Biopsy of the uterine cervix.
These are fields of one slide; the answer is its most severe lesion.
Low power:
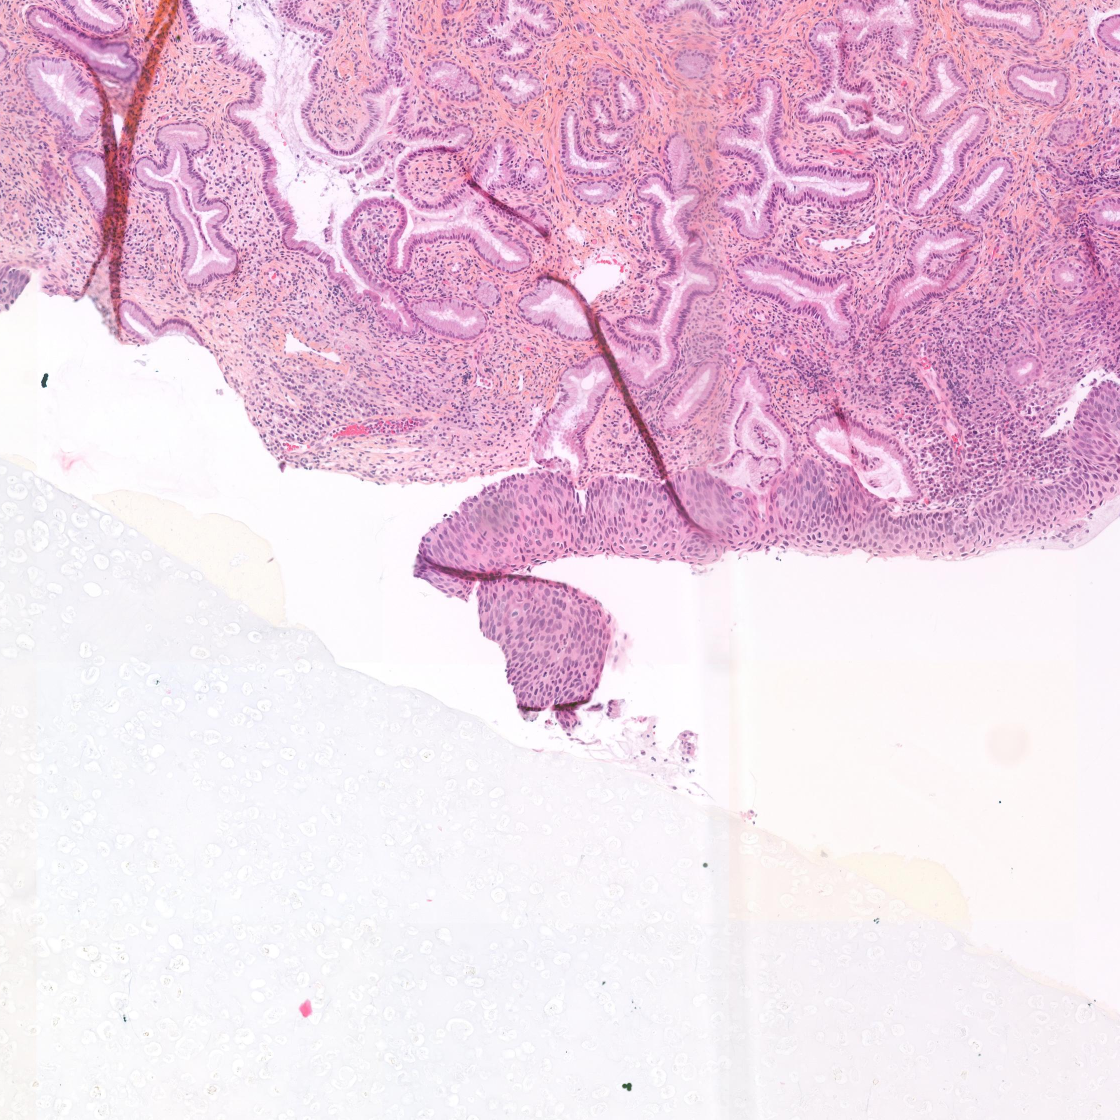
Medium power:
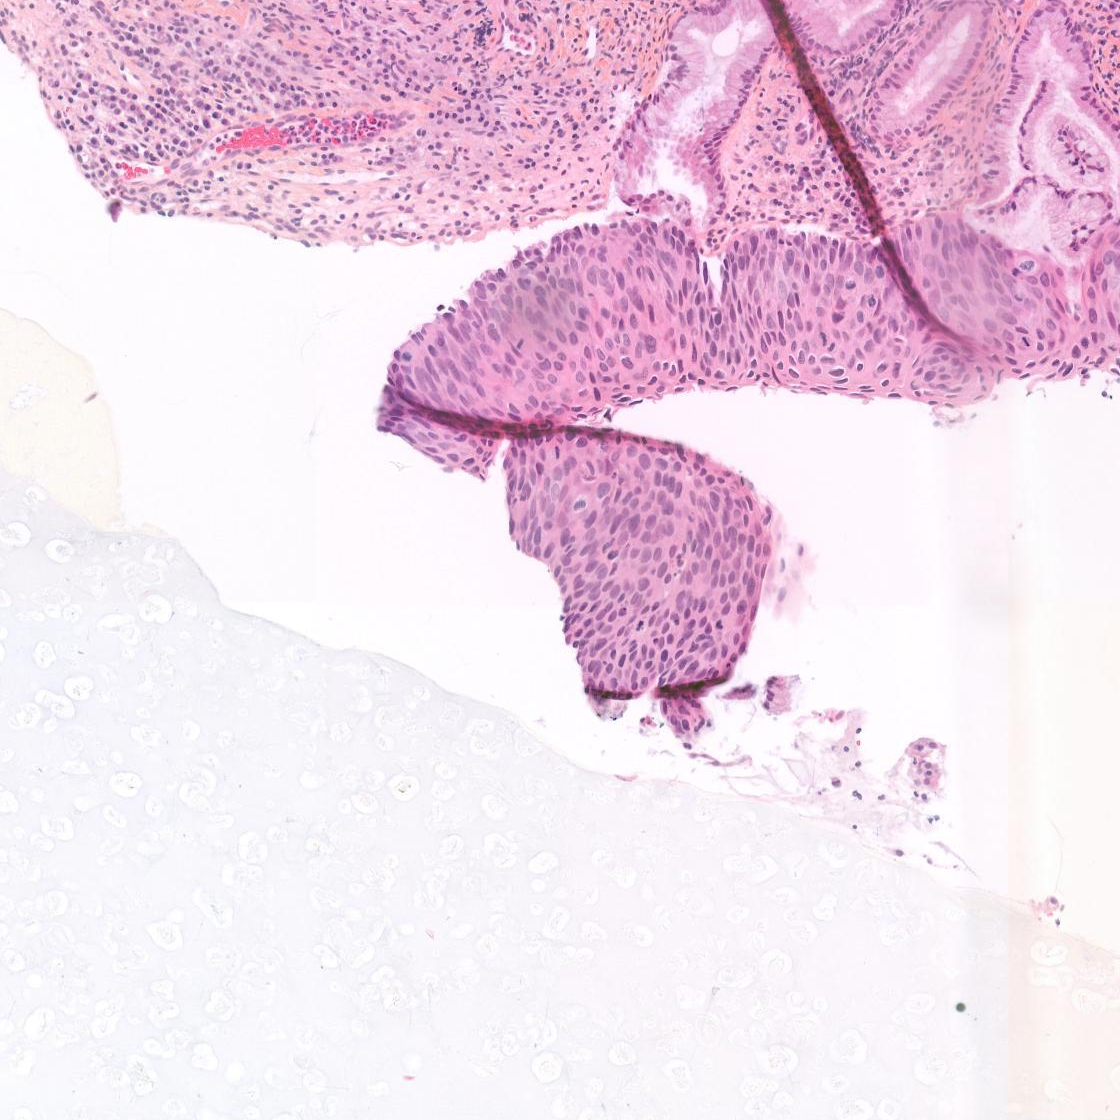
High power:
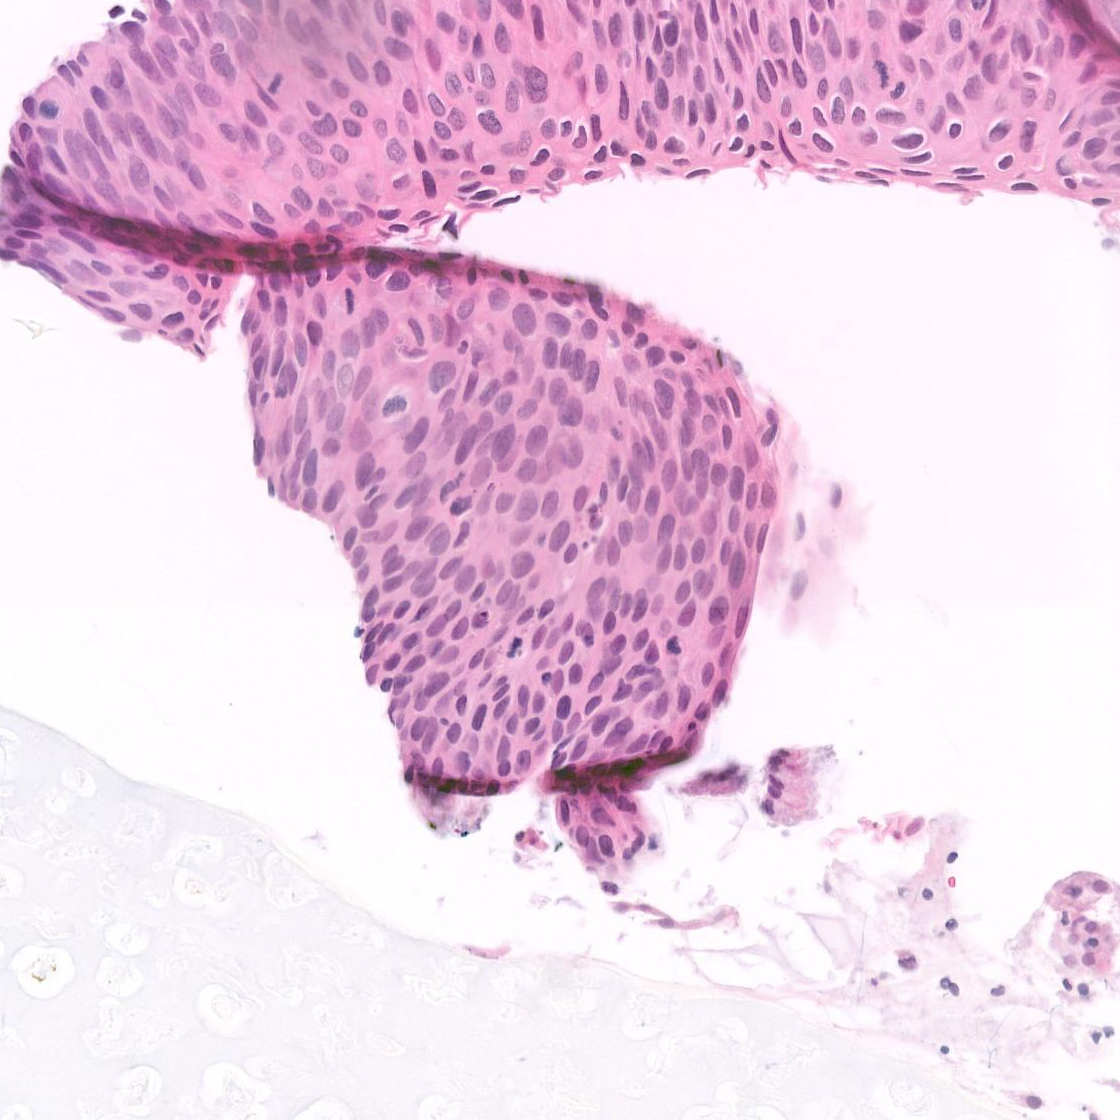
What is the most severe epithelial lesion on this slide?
High-grade squamous intraepithelial lesion.